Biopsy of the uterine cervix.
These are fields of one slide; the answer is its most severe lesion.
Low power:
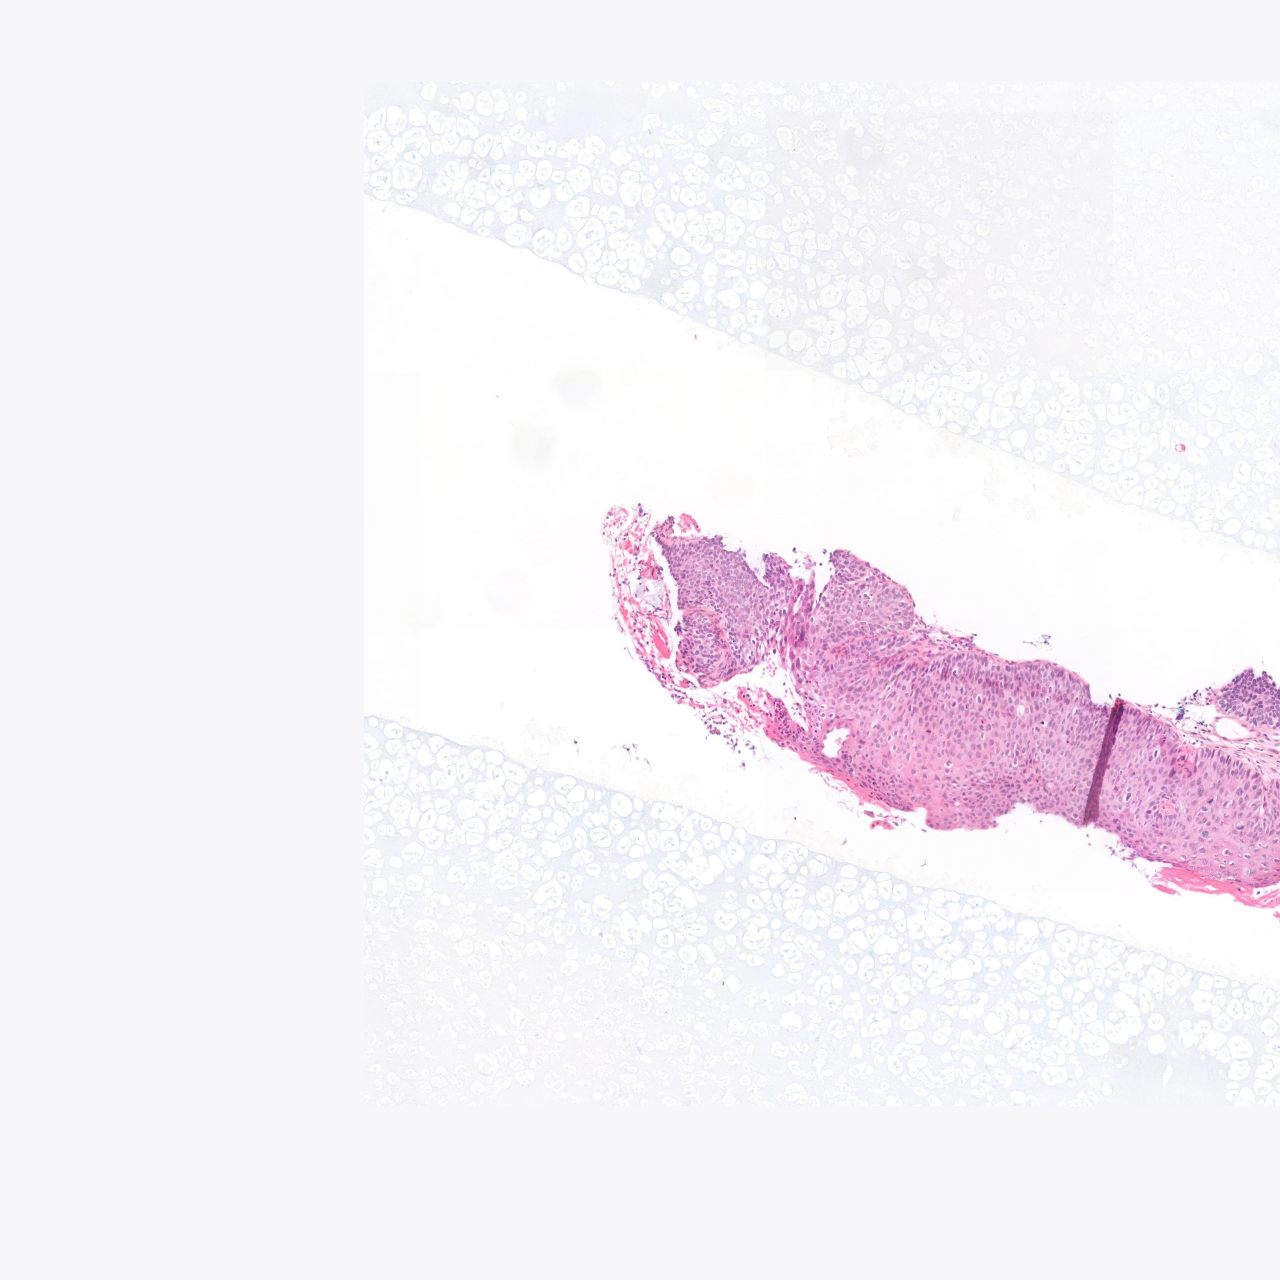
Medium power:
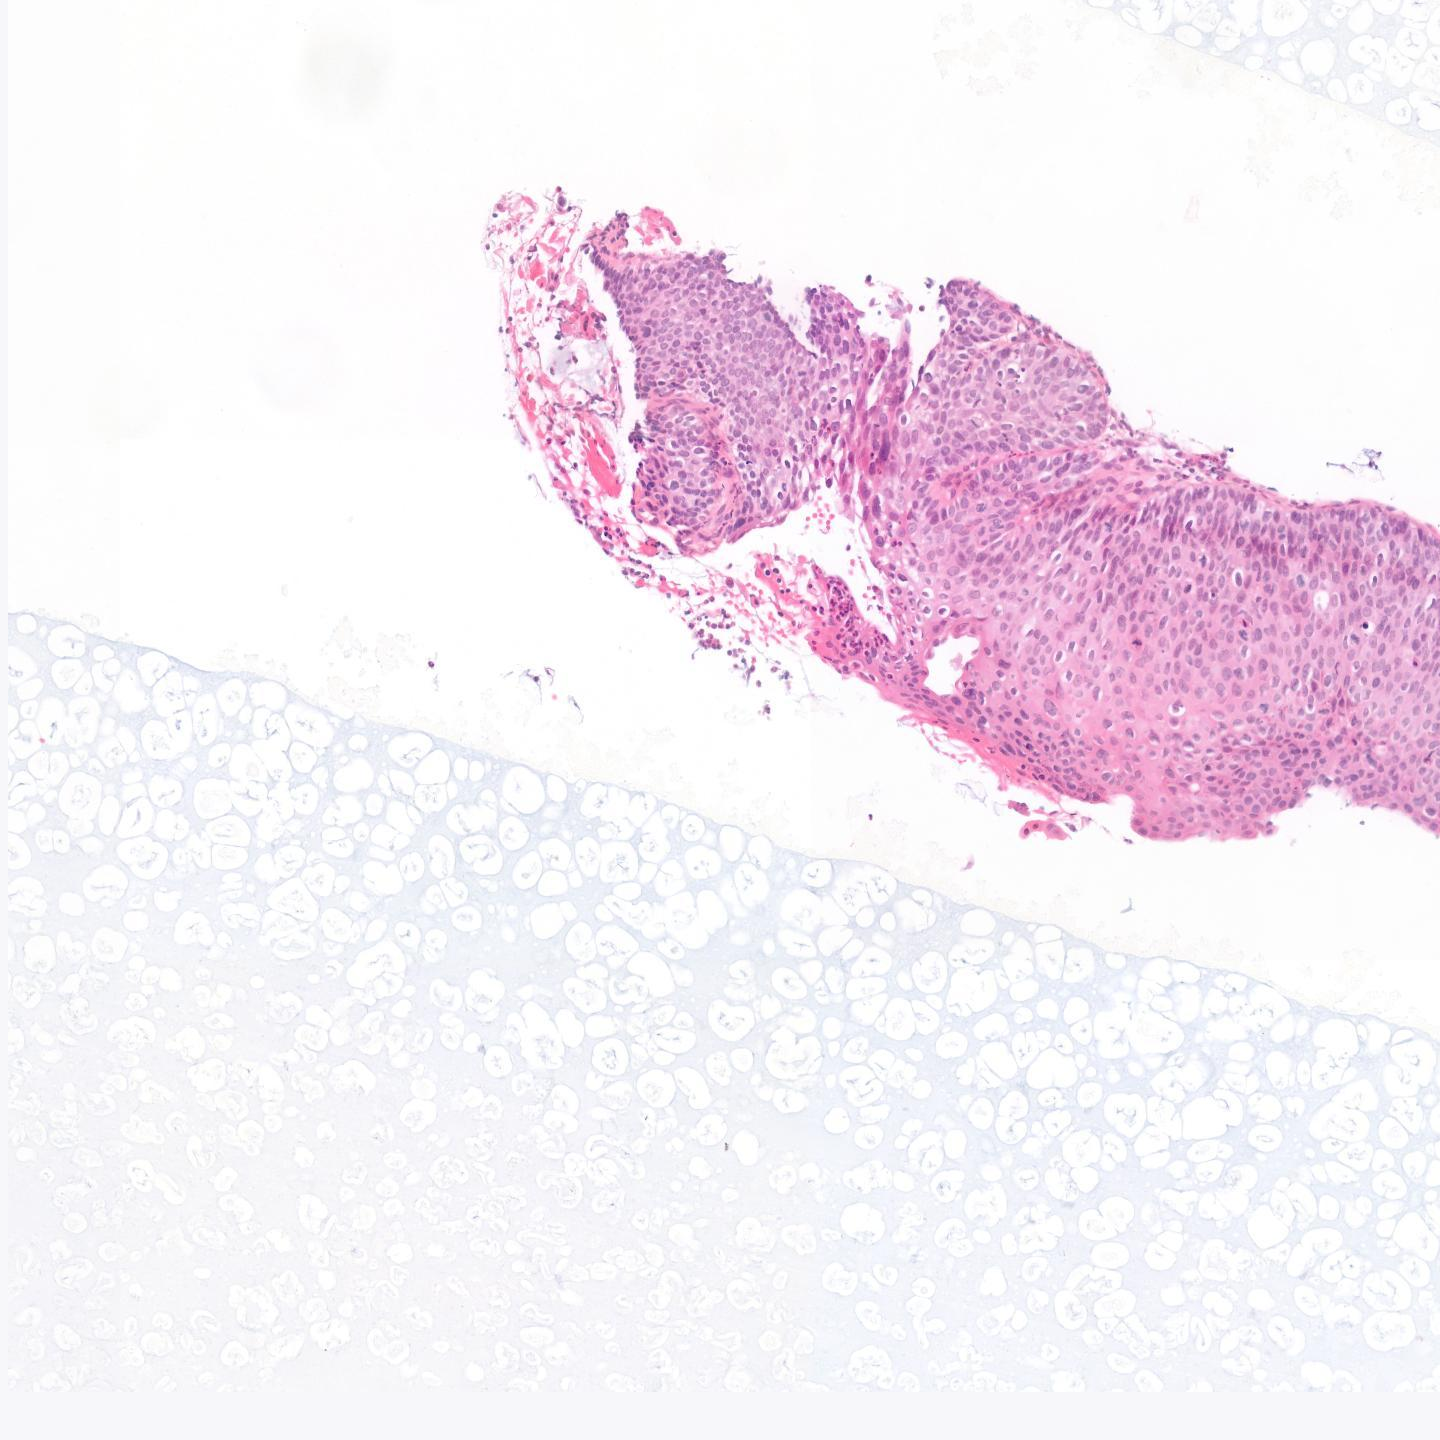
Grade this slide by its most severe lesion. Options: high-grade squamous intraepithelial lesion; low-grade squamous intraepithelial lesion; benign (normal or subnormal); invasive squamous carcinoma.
High-grade squamous intraepithelial lesion.